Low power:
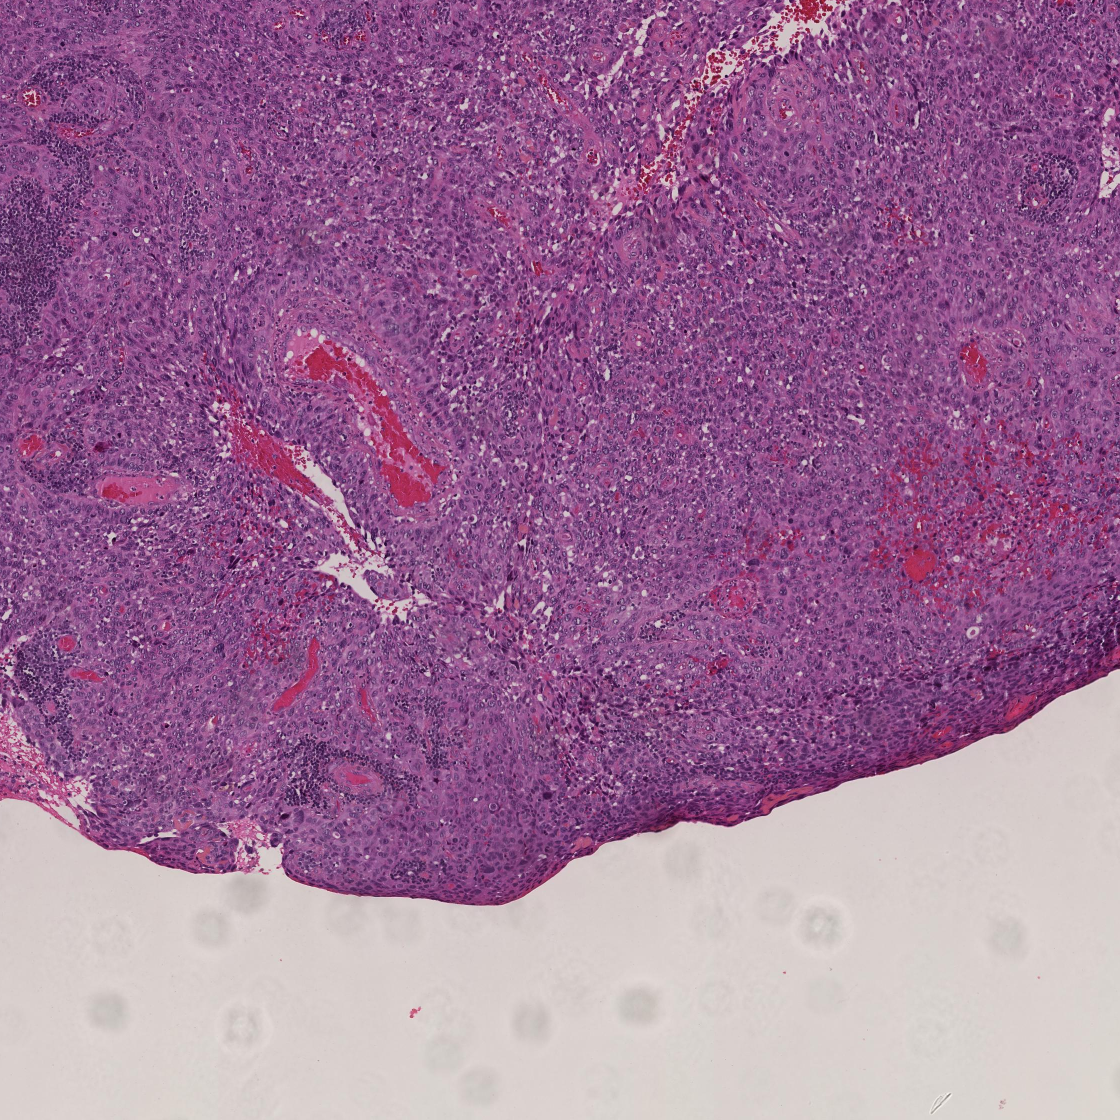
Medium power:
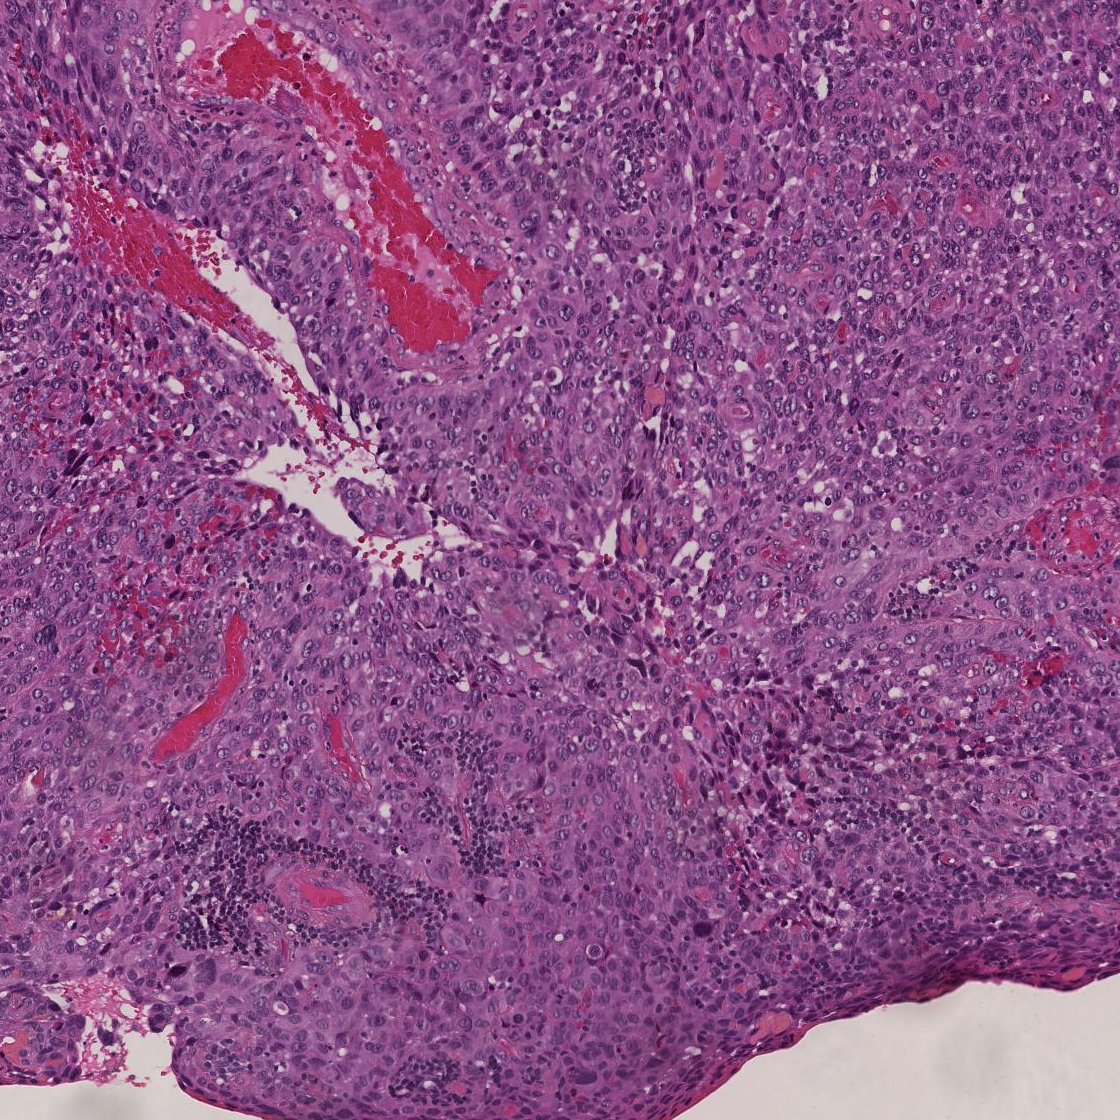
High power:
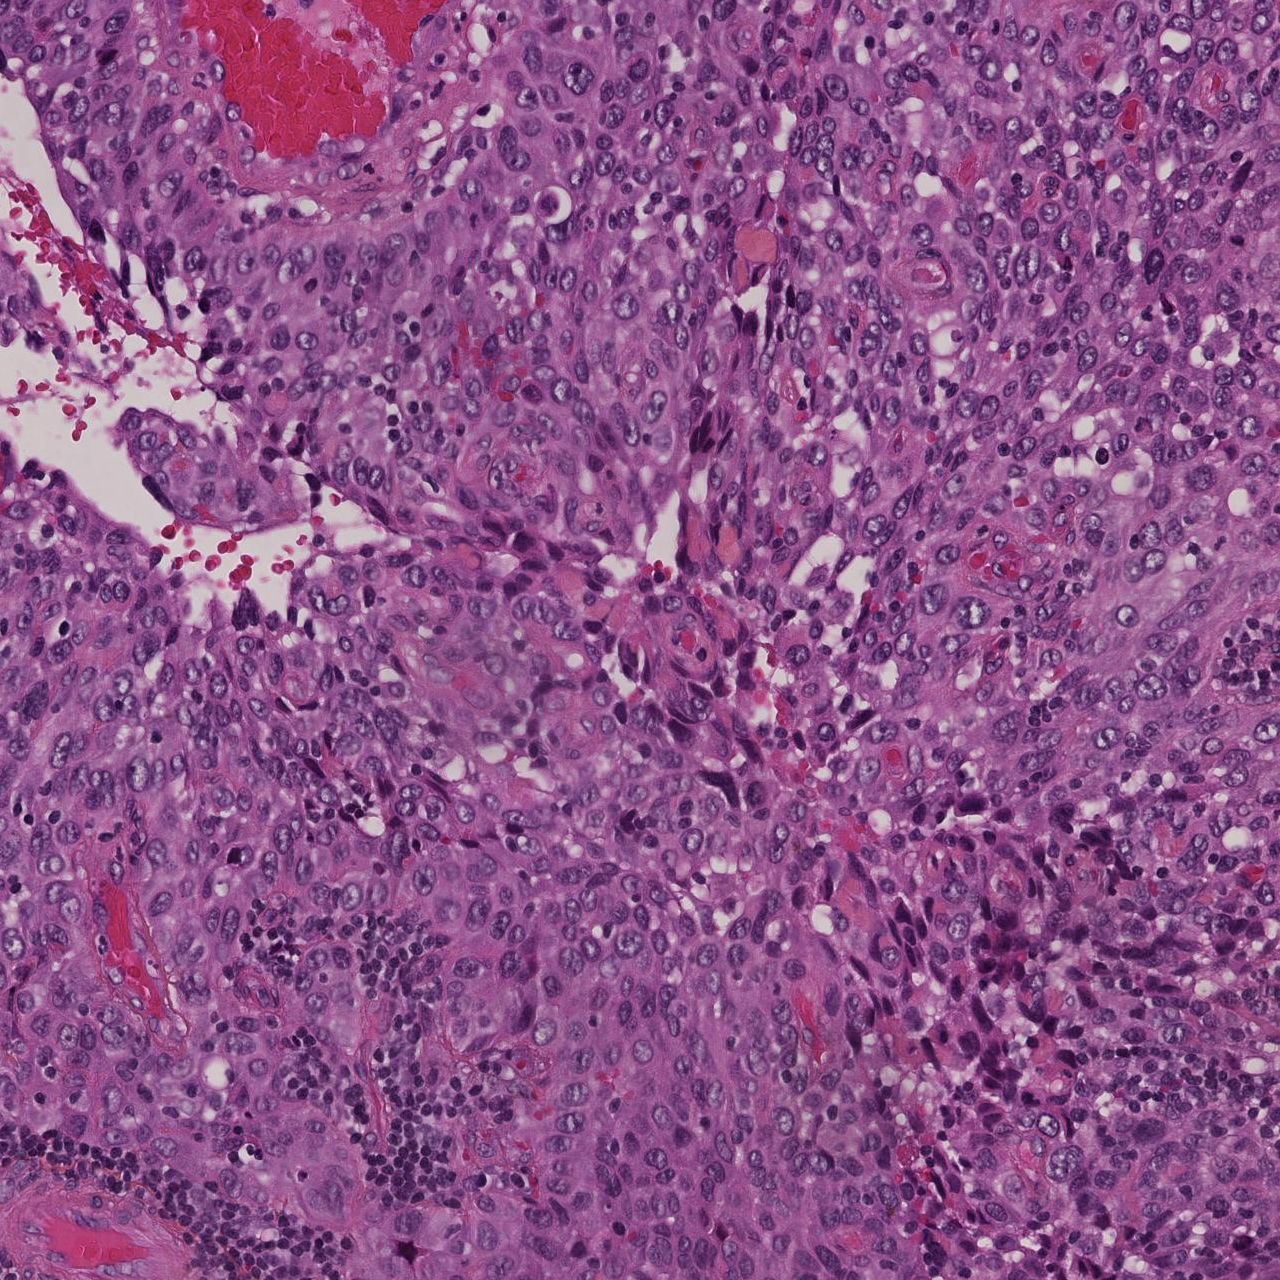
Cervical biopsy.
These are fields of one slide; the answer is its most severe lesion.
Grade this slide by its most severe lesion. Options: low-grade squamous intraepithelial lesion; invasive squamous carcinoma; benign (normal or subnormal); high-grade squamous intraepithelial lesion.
Invasive squamous carcinoma.